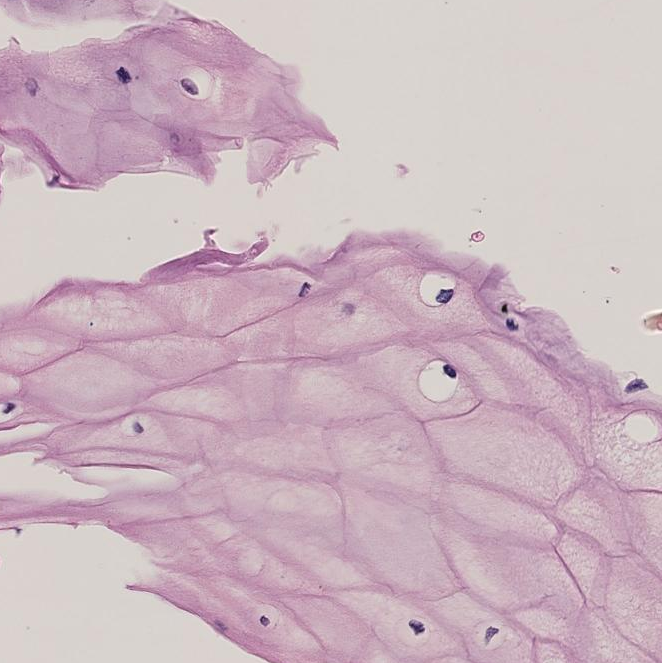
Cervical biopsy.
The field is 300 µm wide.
Benign (normal or subnormal).